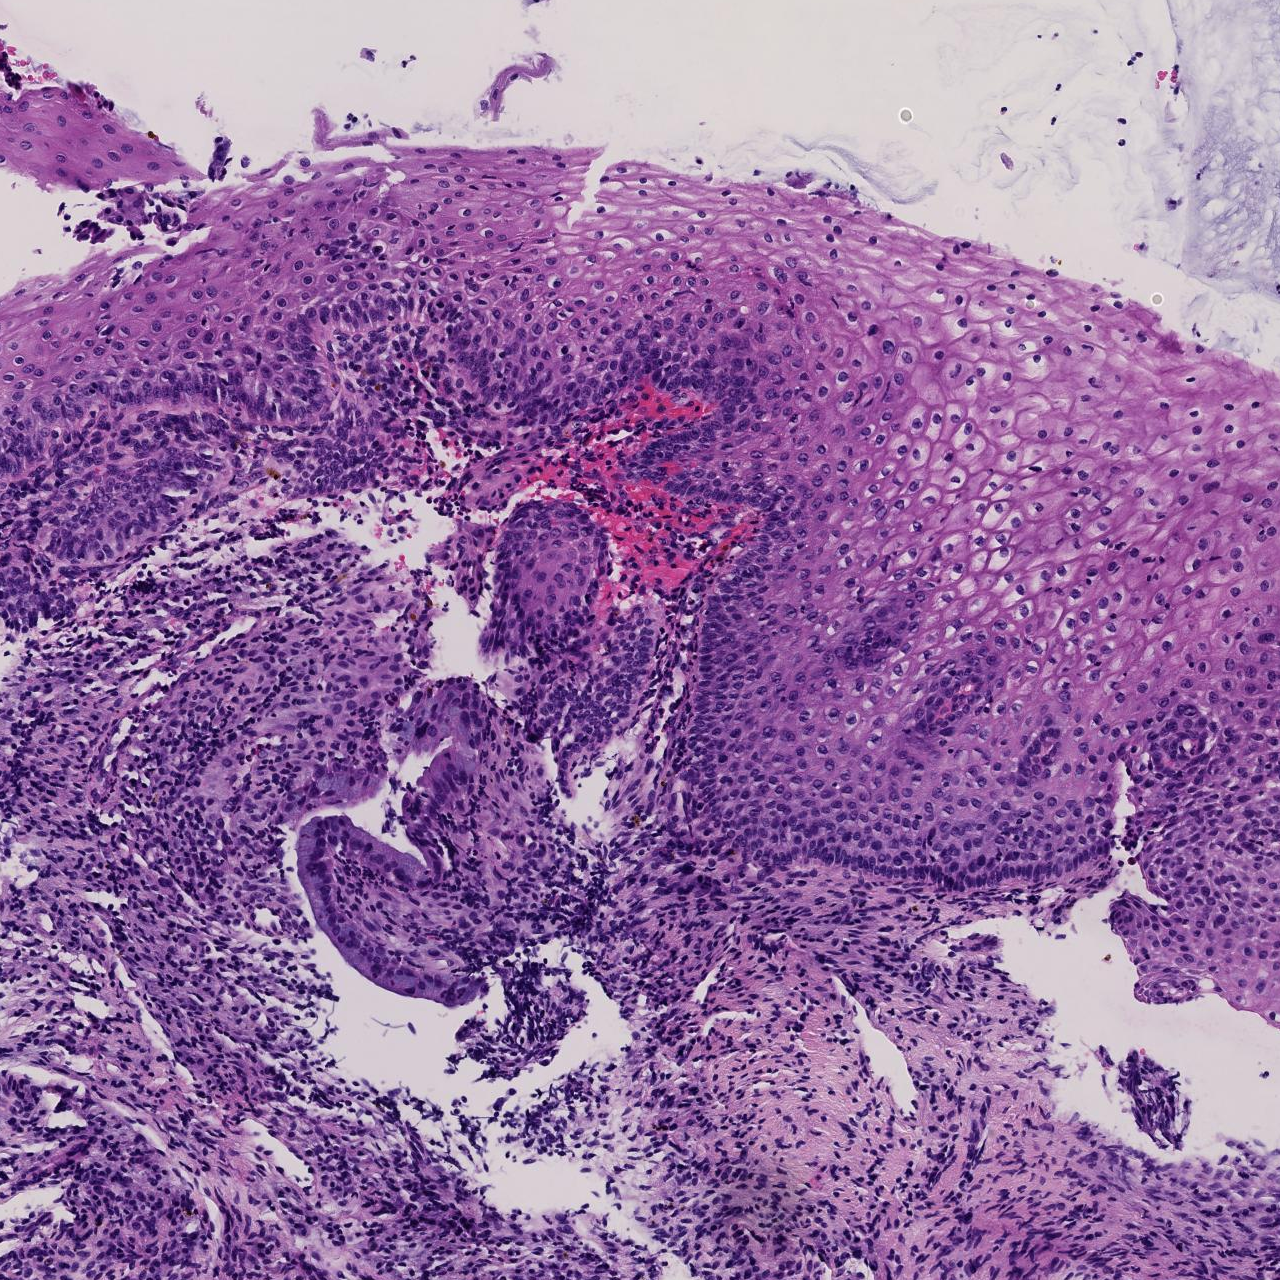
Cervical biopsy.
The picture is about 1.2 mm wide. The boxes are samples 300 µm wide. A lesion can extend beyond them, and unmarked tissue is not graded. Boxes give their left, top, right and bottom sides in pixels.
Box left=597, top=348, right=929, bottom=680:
Benign.
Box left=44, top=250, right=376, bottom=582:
Benign.
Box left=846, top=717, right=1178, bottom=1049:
Benign.